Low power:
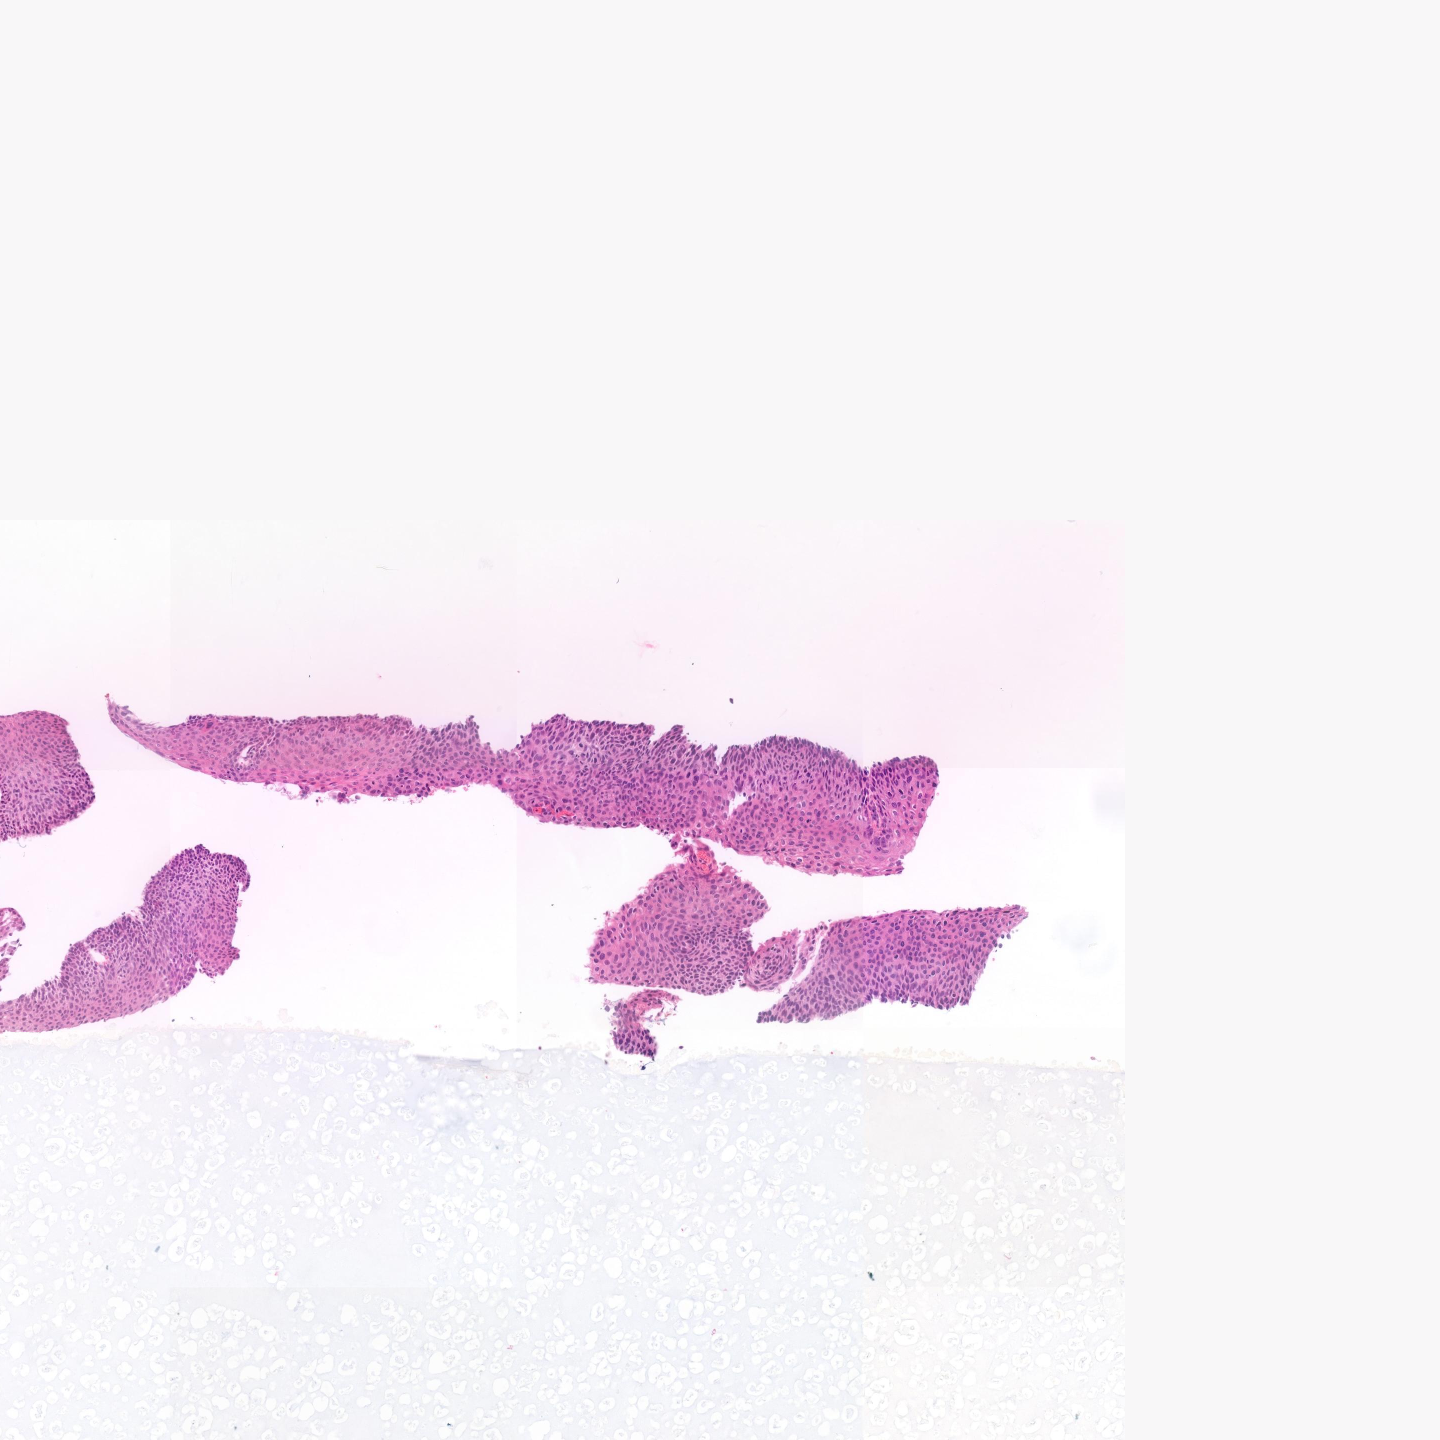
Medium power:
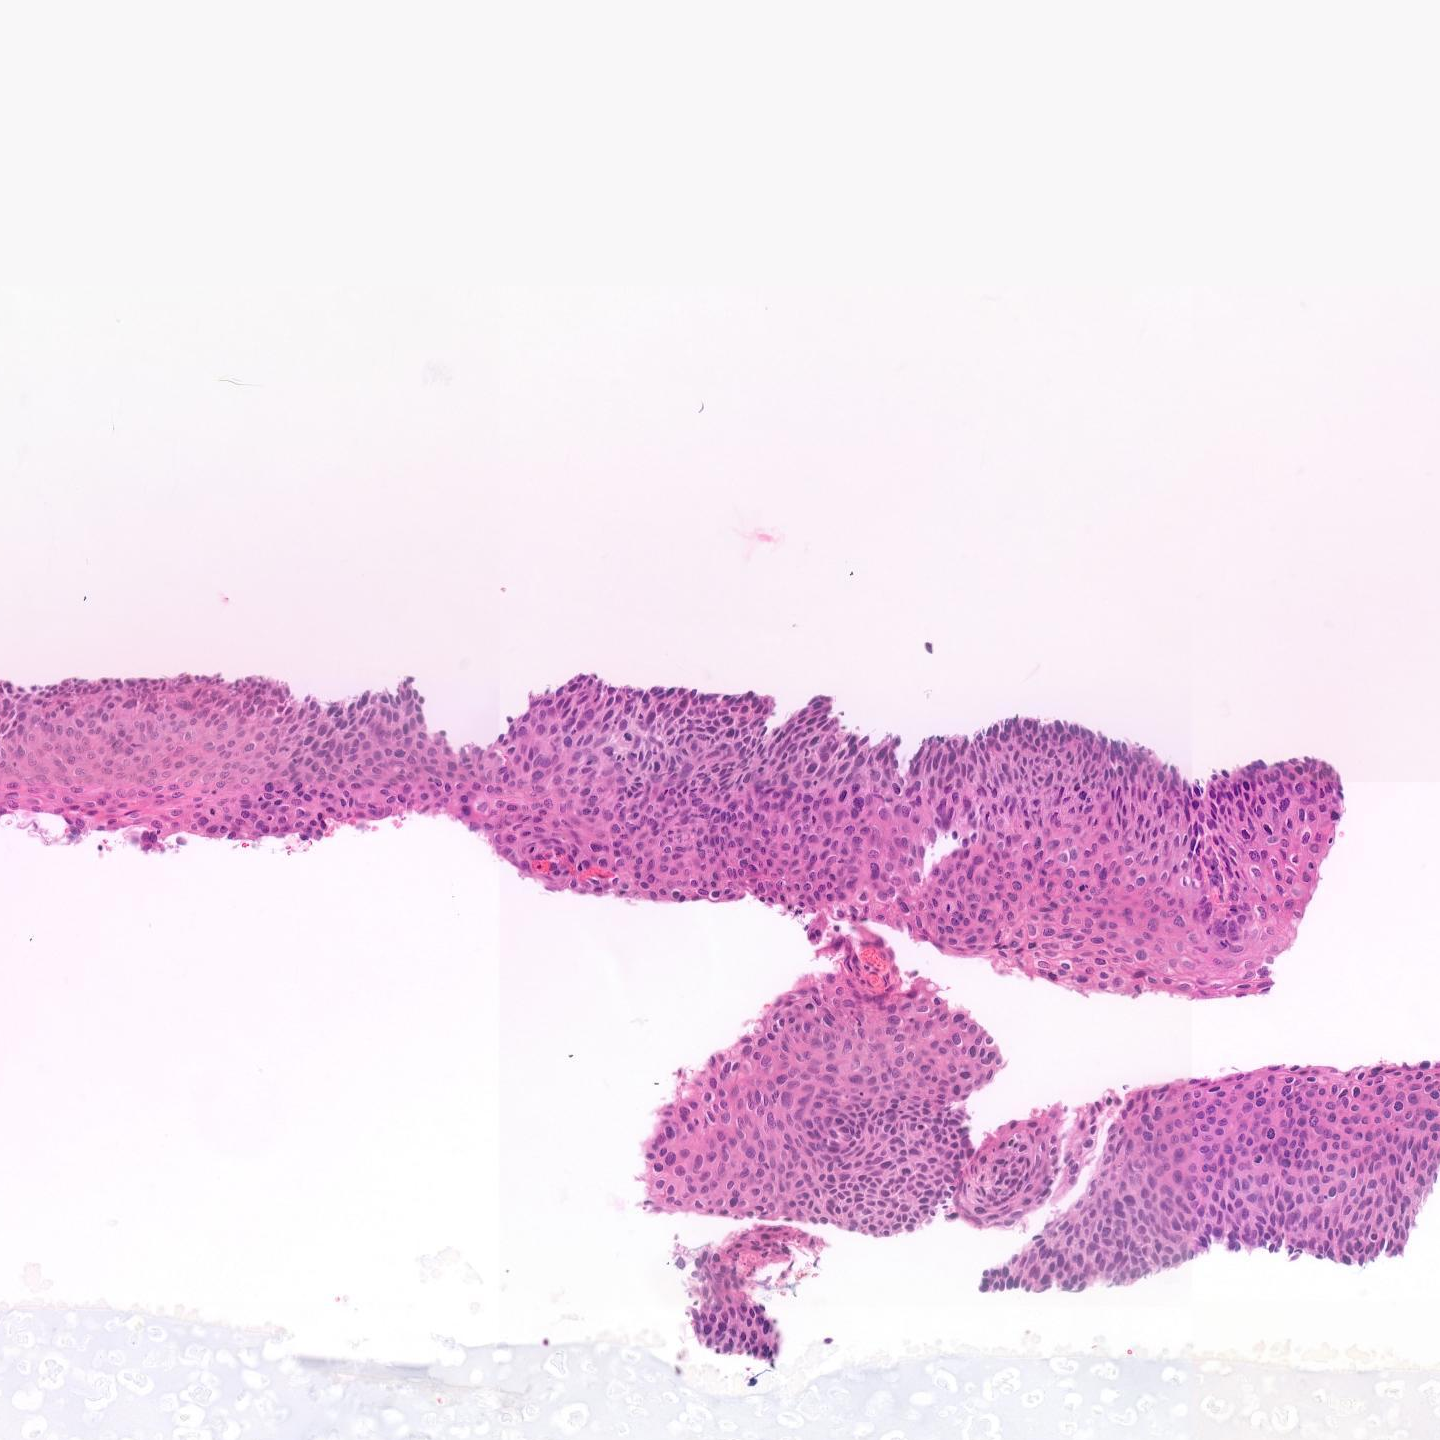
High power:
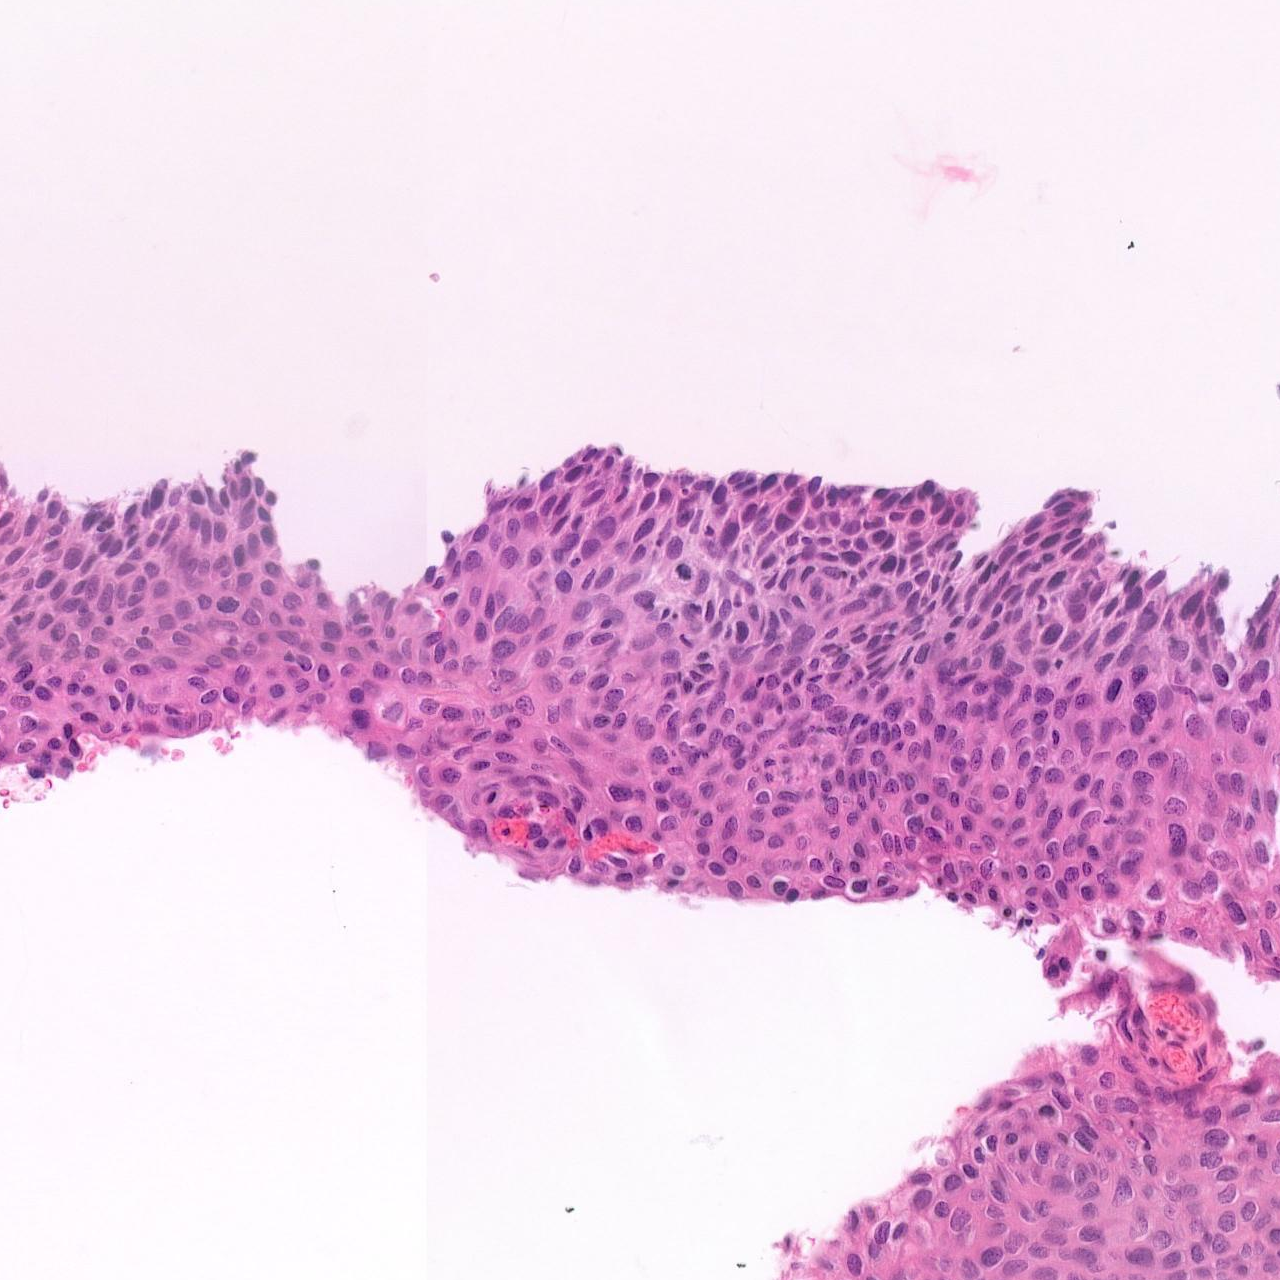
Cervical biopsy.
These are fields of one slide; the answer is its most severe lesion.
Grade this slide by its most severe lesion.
Slide grade: HSIL (high-grade squamous intraepithelial lesion).